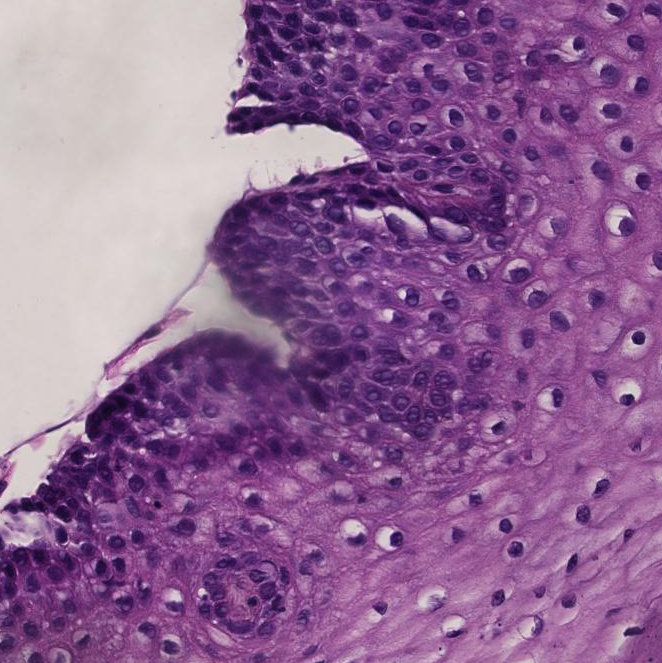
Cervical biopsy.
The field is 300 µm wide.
Benign (normal or subnormal).